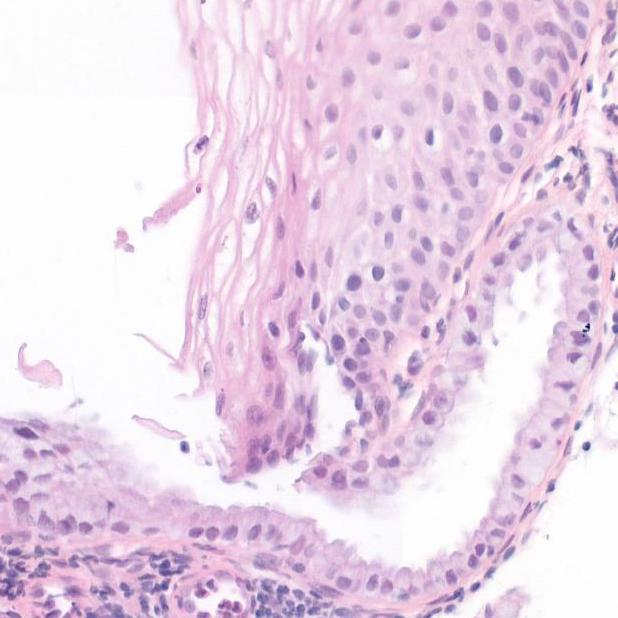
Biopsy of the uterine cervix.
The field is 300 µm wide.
Benign.